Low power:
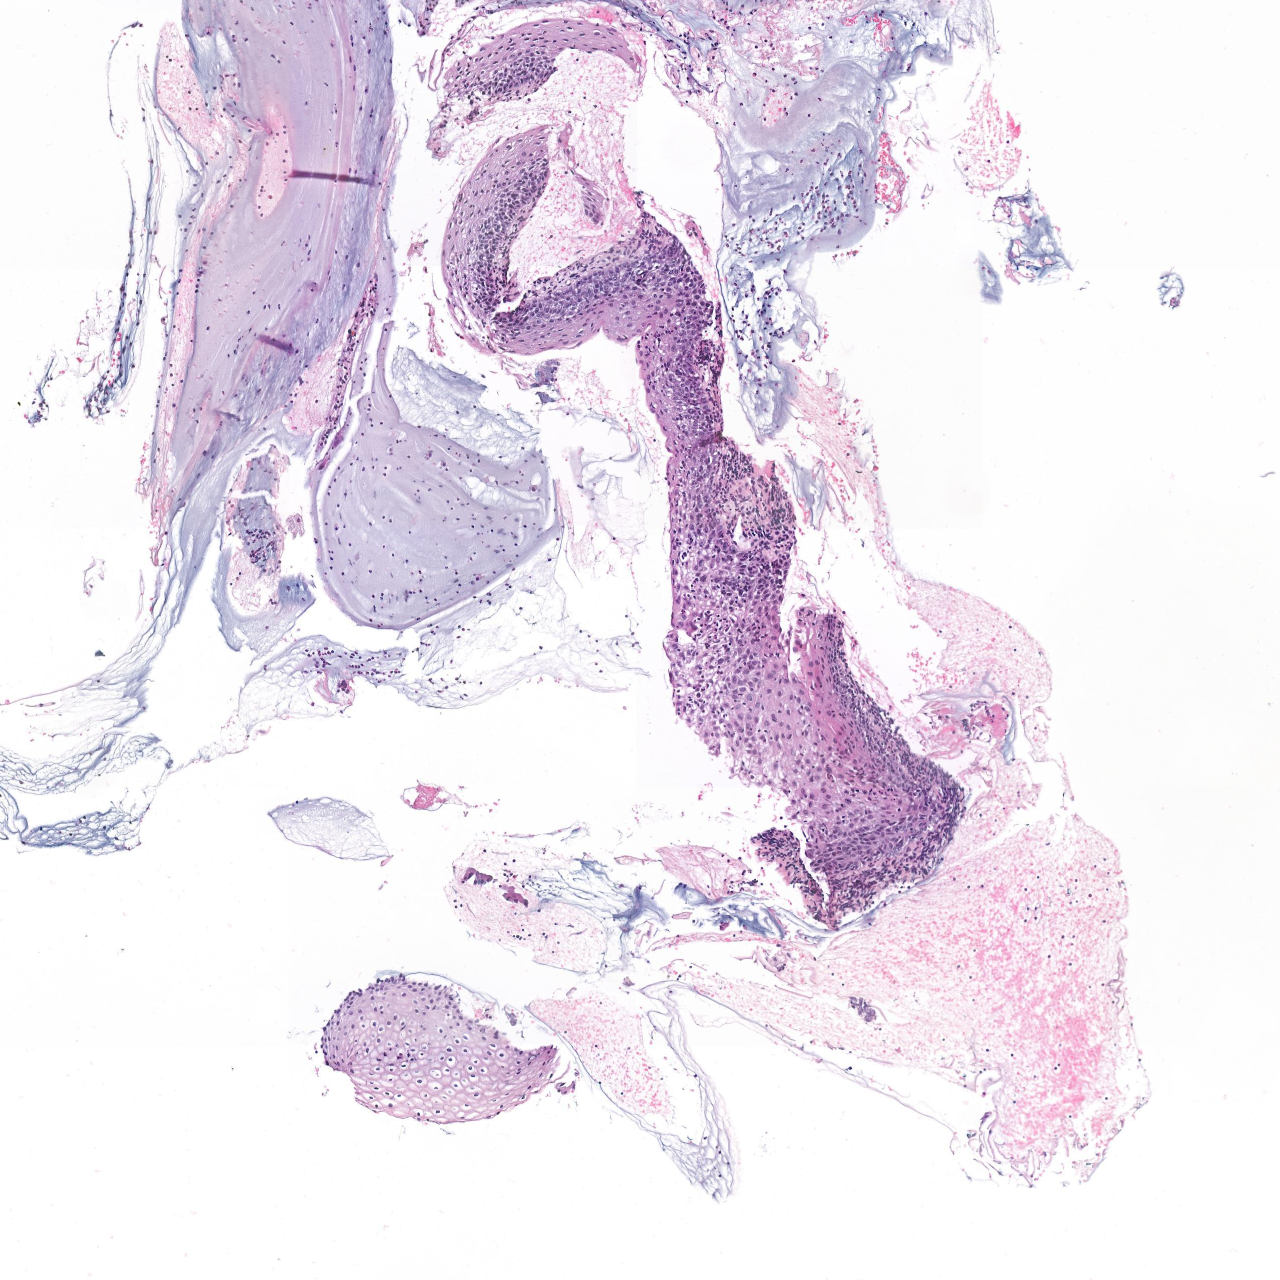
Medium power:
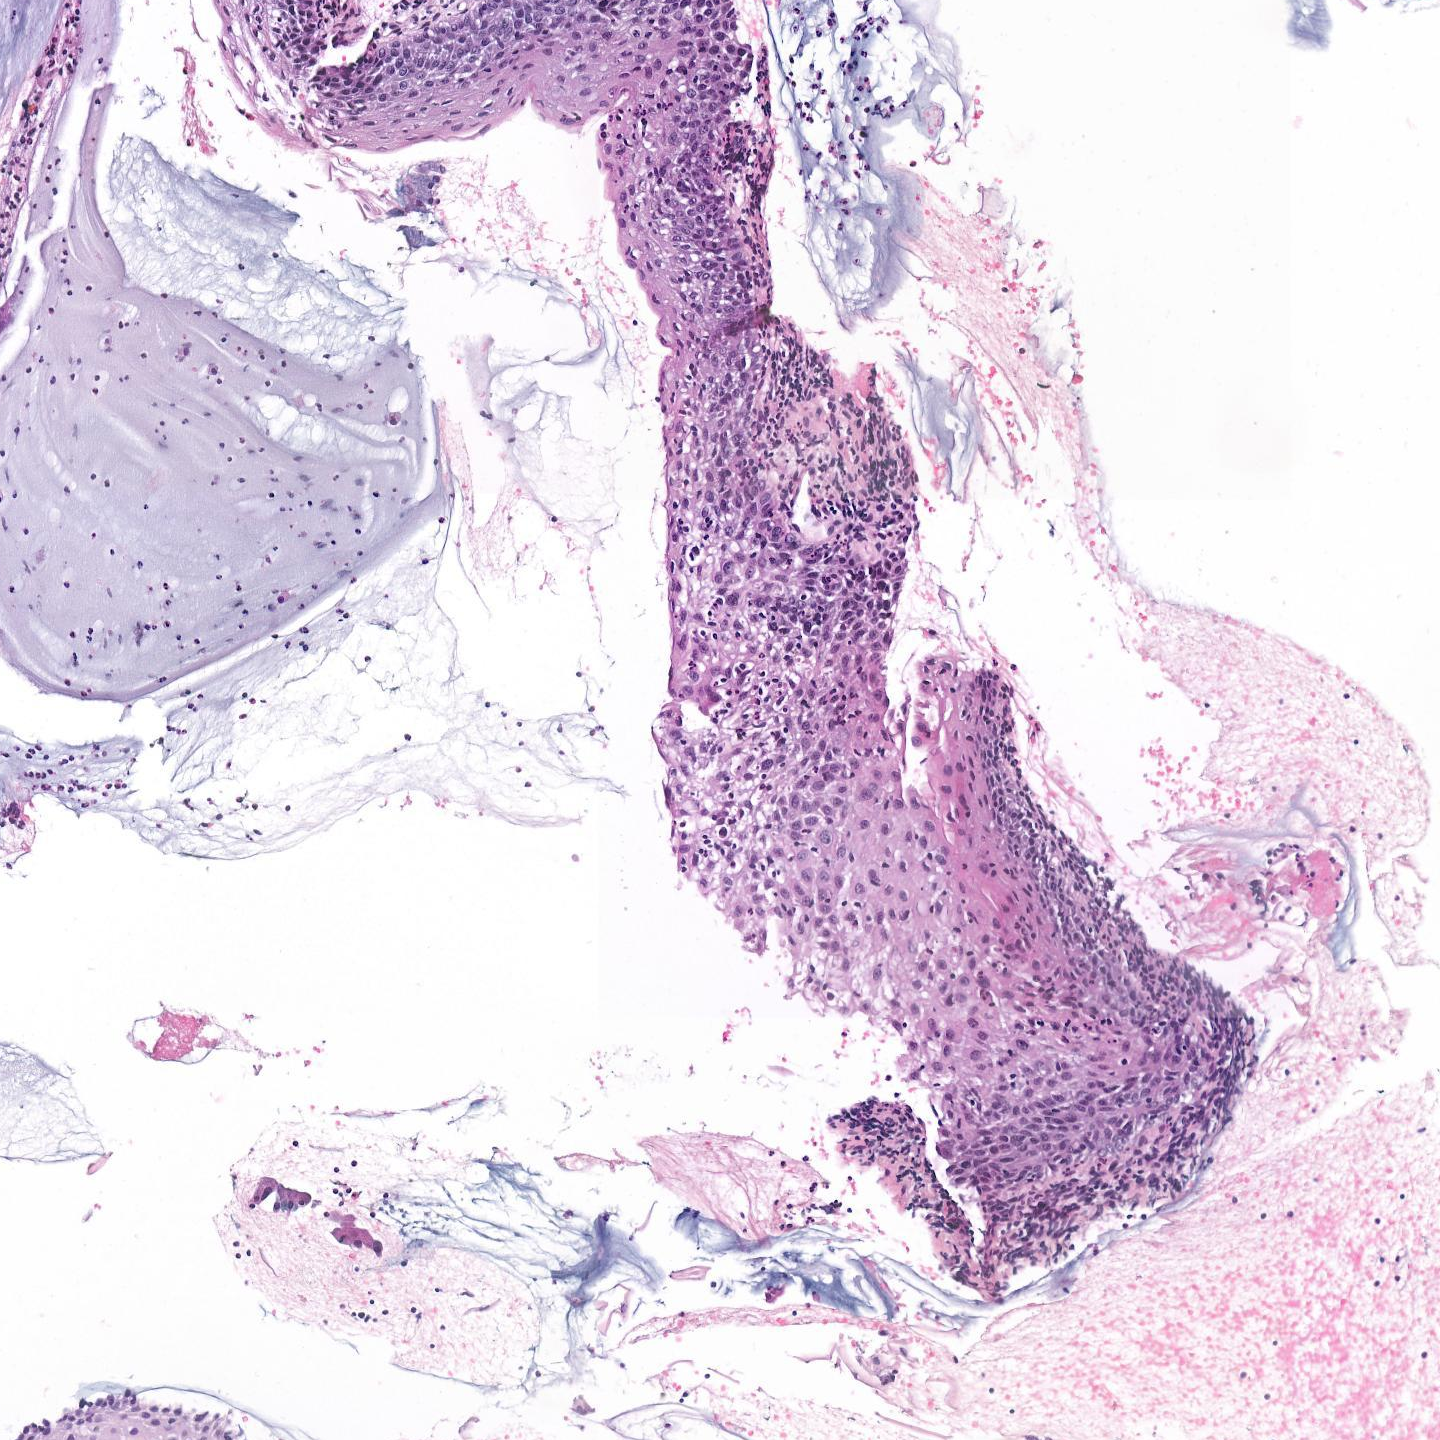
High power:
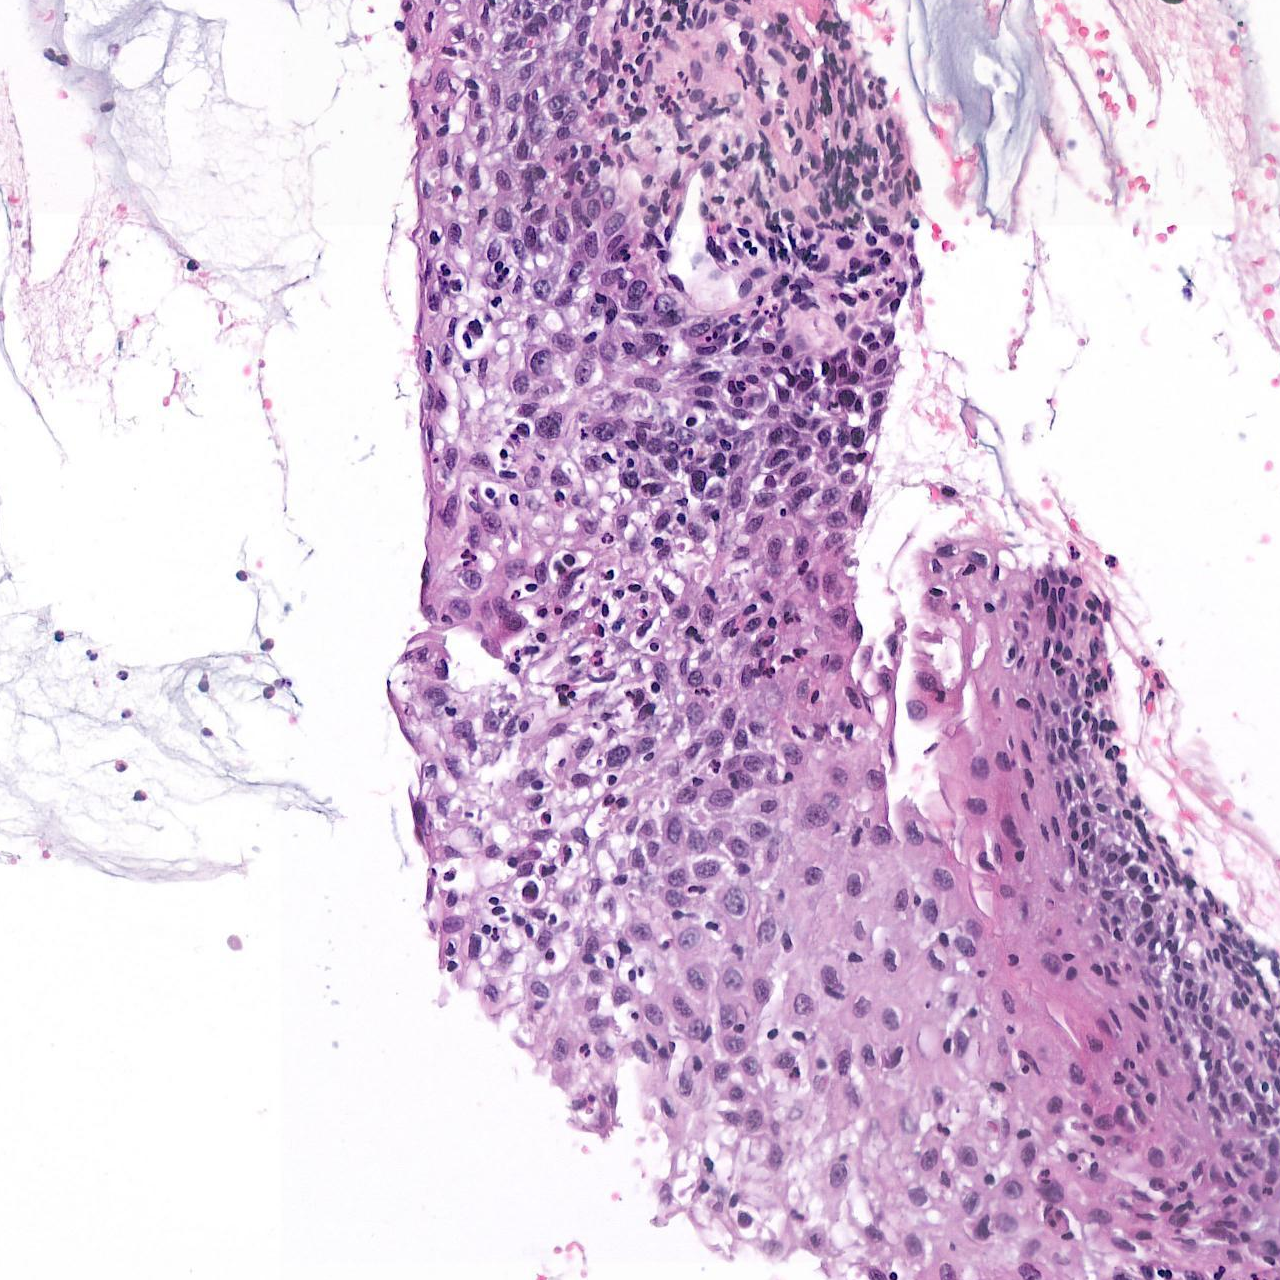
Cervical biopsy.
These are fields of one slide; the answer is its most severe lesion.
Slide grade: low-grade squamous intraepithelial lesion.